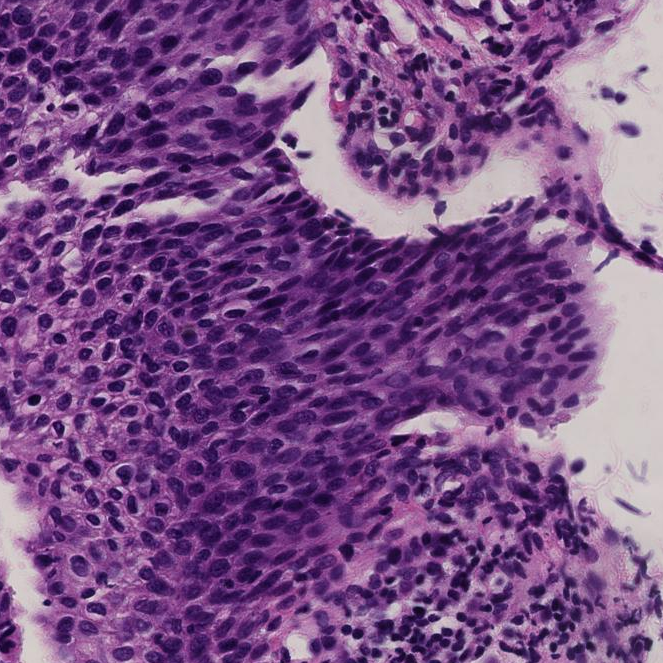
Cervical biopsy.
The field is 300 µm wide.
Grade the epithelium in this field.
HSIL (high-grade squamous intraepithelial lesion).